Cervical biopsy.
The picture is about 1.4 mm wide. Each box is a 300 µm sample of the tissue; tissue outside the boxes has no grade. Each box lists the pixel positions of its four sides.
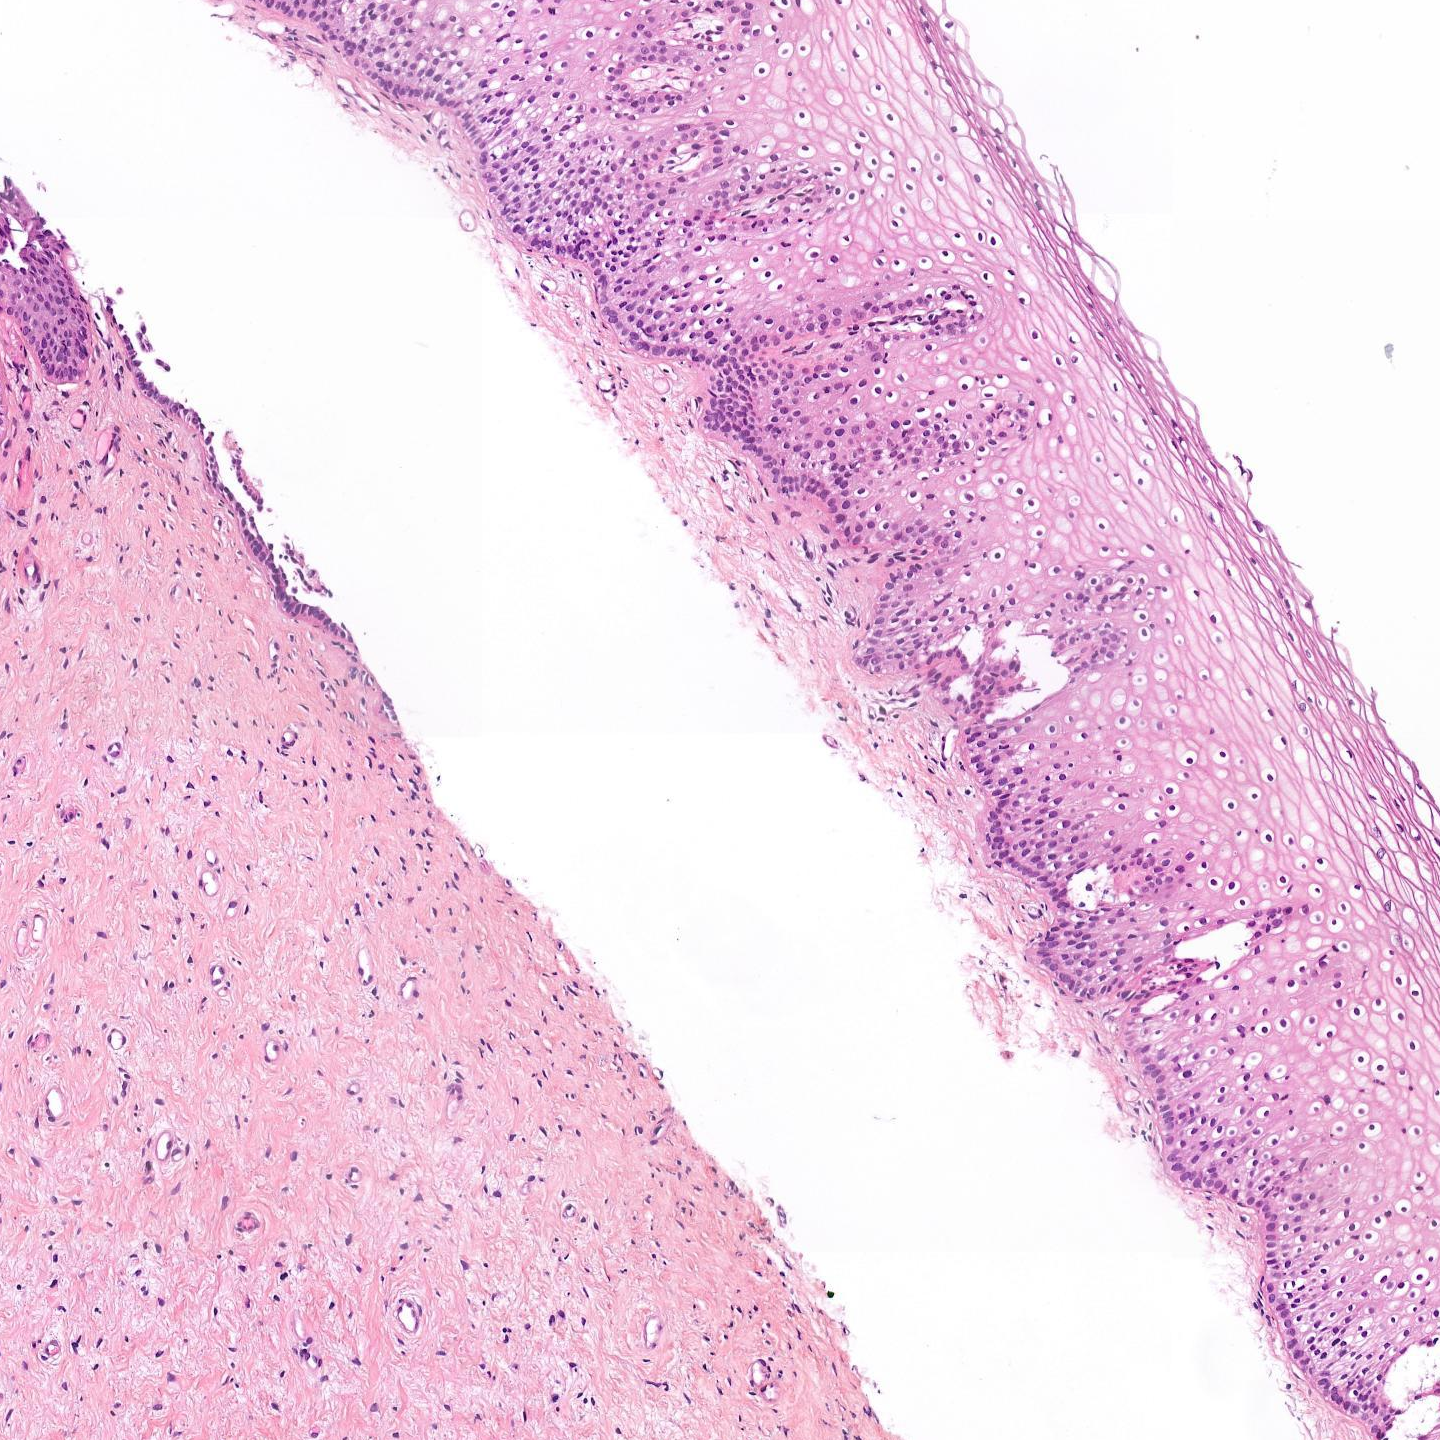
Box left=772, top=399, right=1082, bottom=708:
Benign (normal or subnormal).